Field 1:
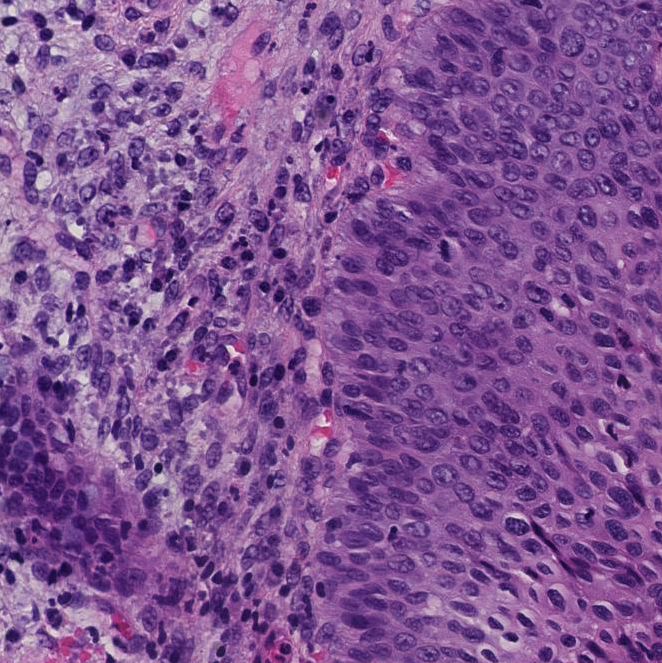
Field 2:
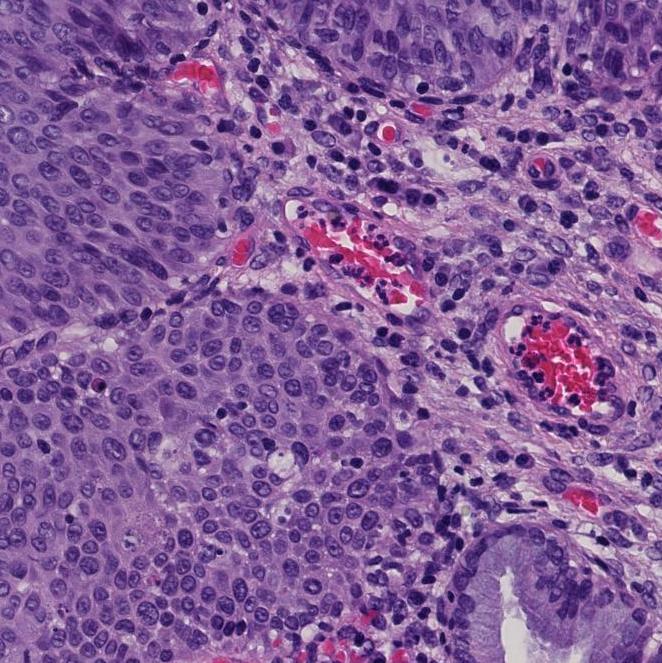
Biopsy of the uterine cervix.
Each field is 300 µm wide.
Field 1: HSIL (high-grade squamous intraepithelial lesion).
Field 2: HSIL (high-grade squamous intraepithelial lesion).